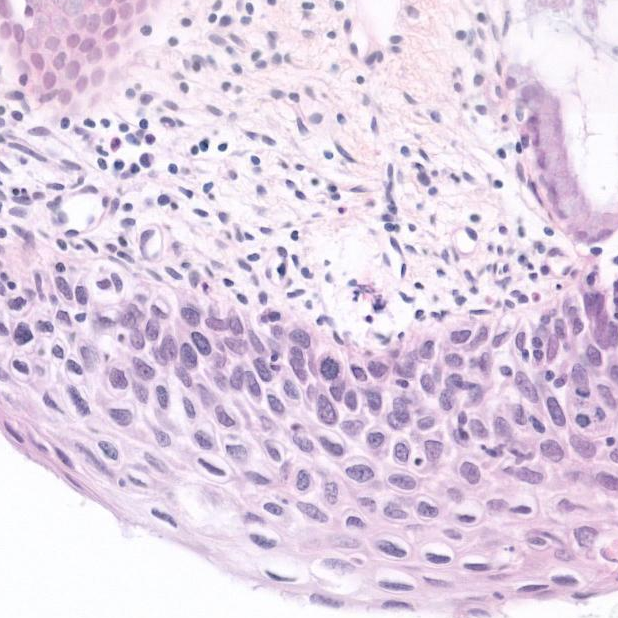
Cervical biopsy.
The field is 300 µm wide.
HSIL (high-grade squamous intraepithelial lesion).